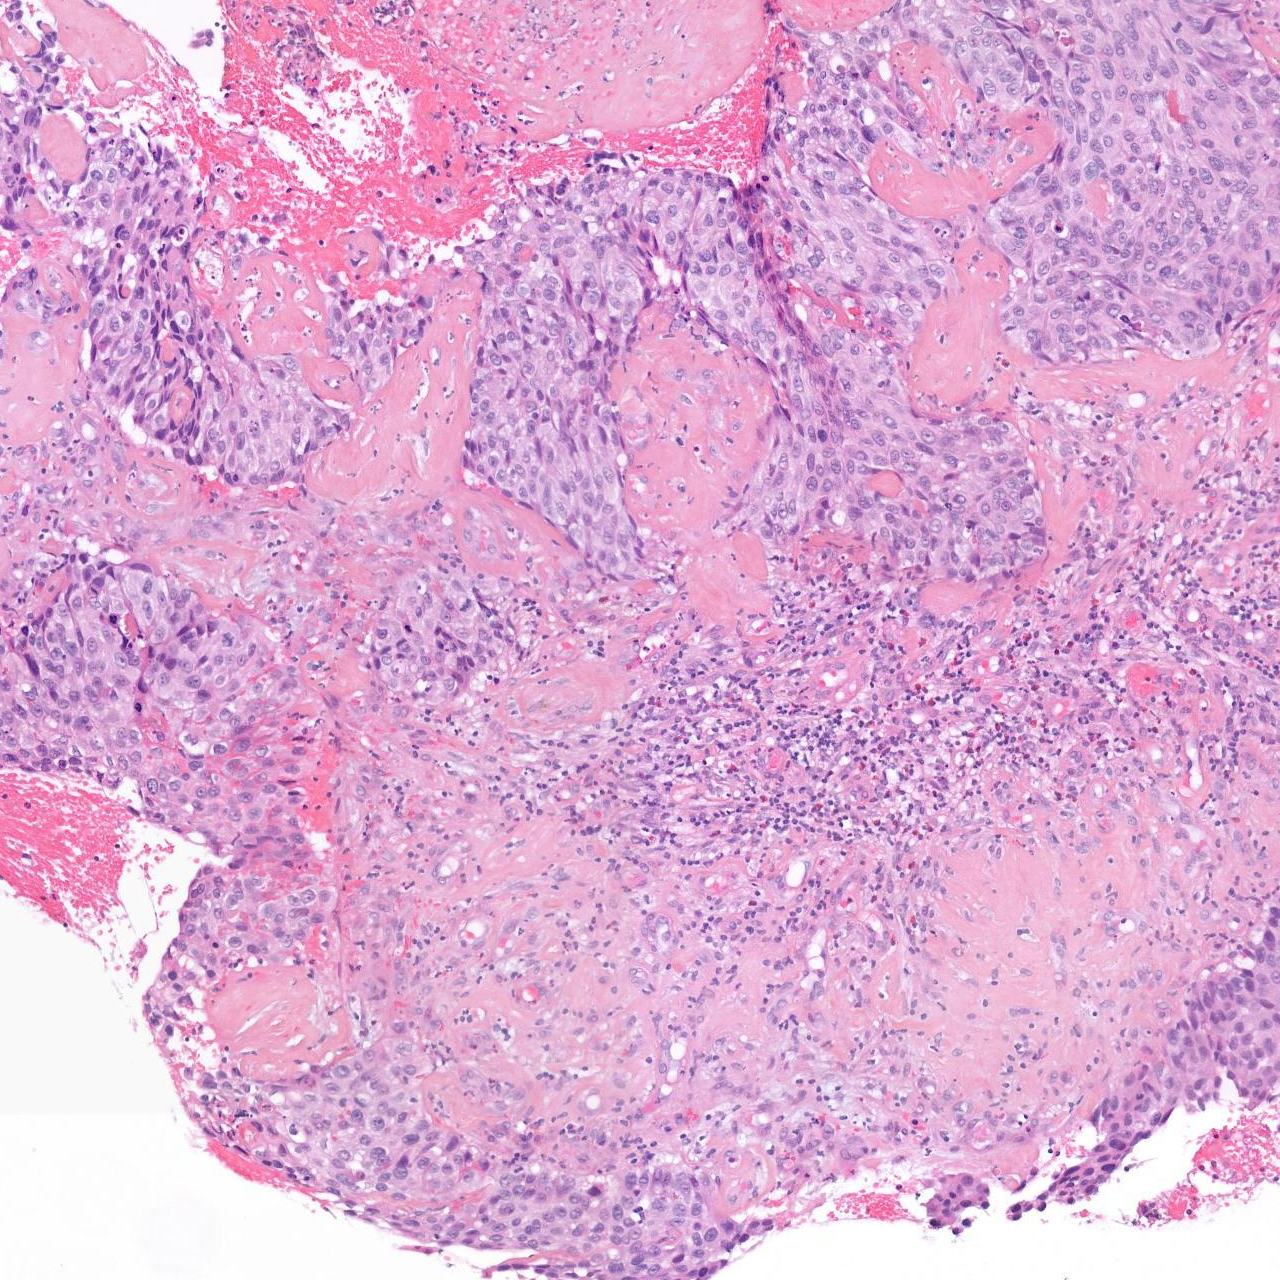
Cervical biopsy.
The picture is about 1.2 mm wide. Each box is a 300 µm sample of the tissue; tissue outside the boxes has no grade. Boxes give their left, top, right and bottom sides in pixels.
Invasive squamous carcinoma: left=872, top=327, right=1181, bottom=636; left=268, top=547, right=578, bottom=857